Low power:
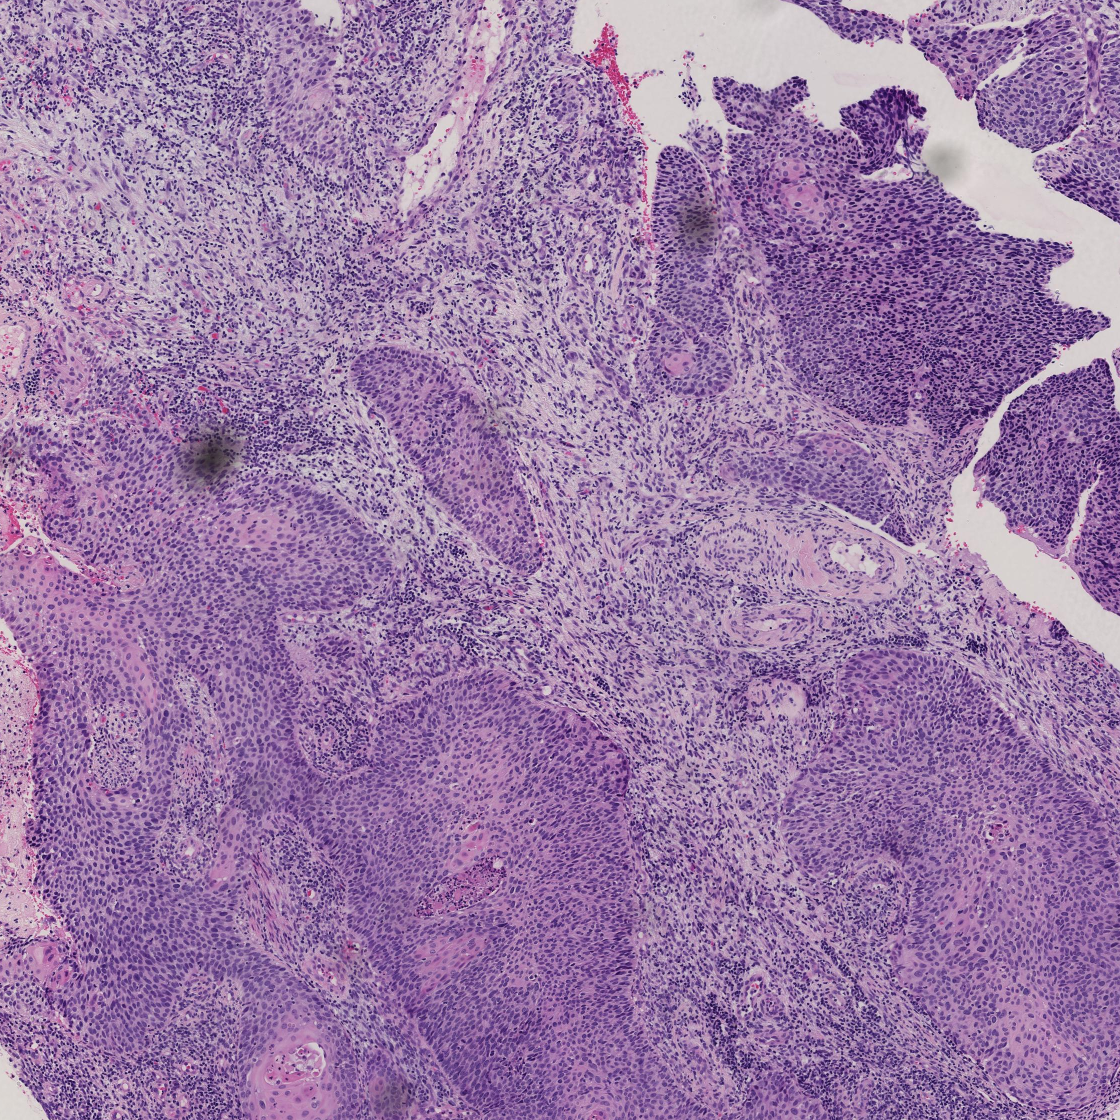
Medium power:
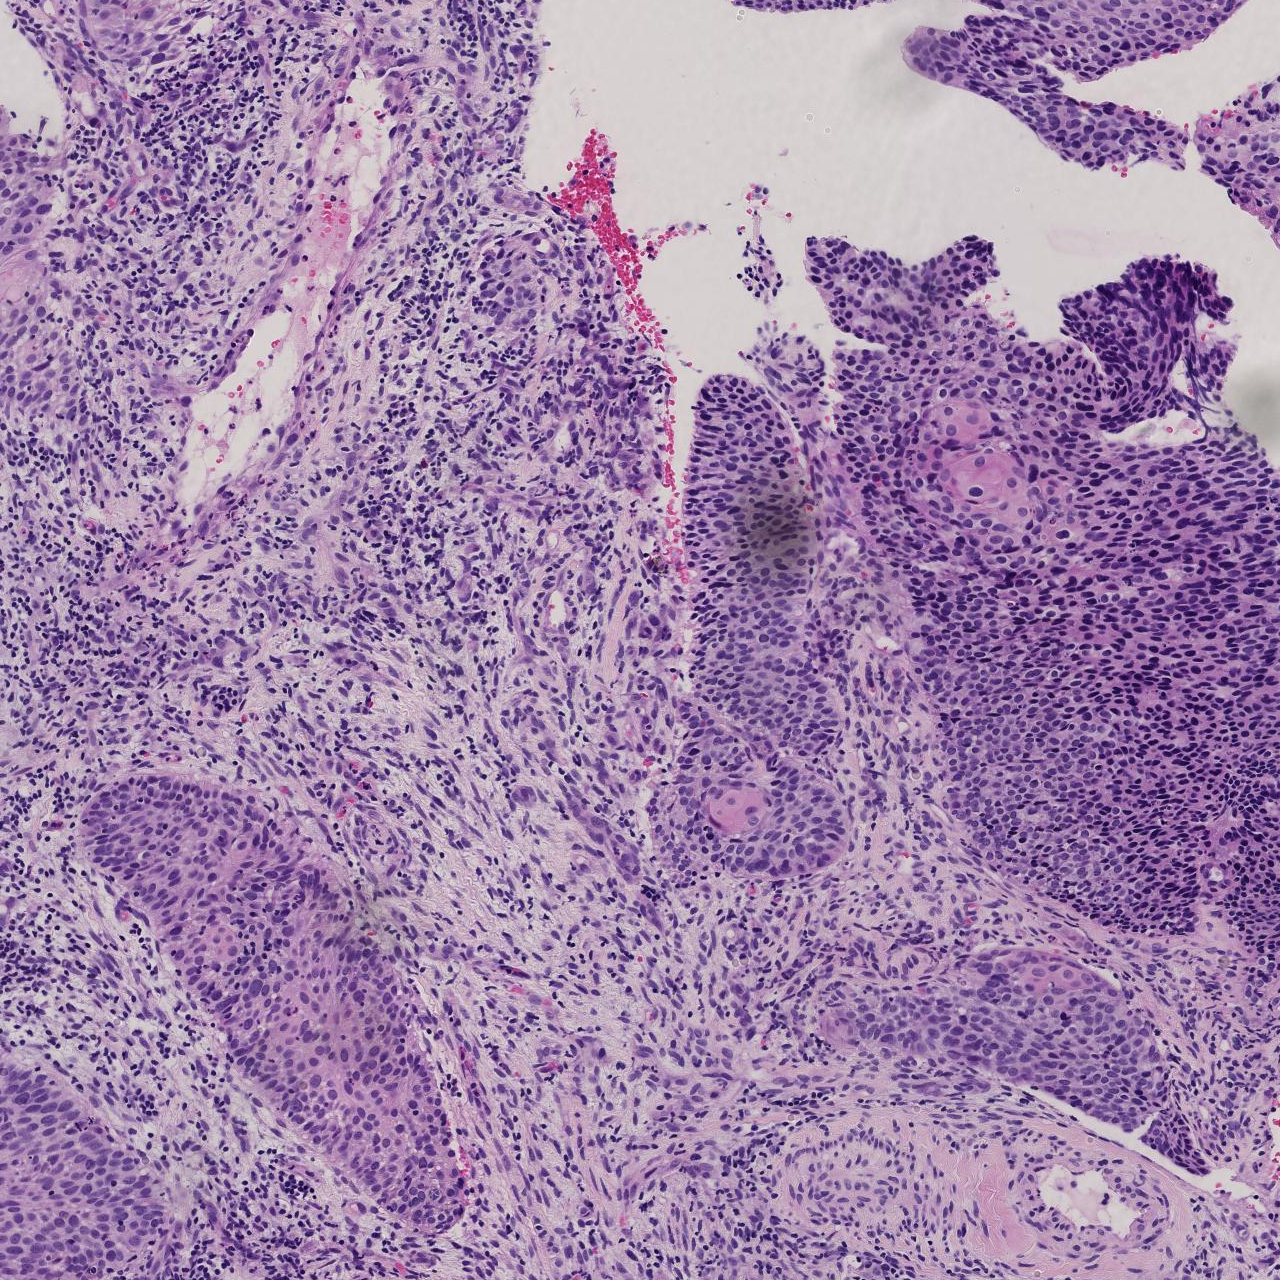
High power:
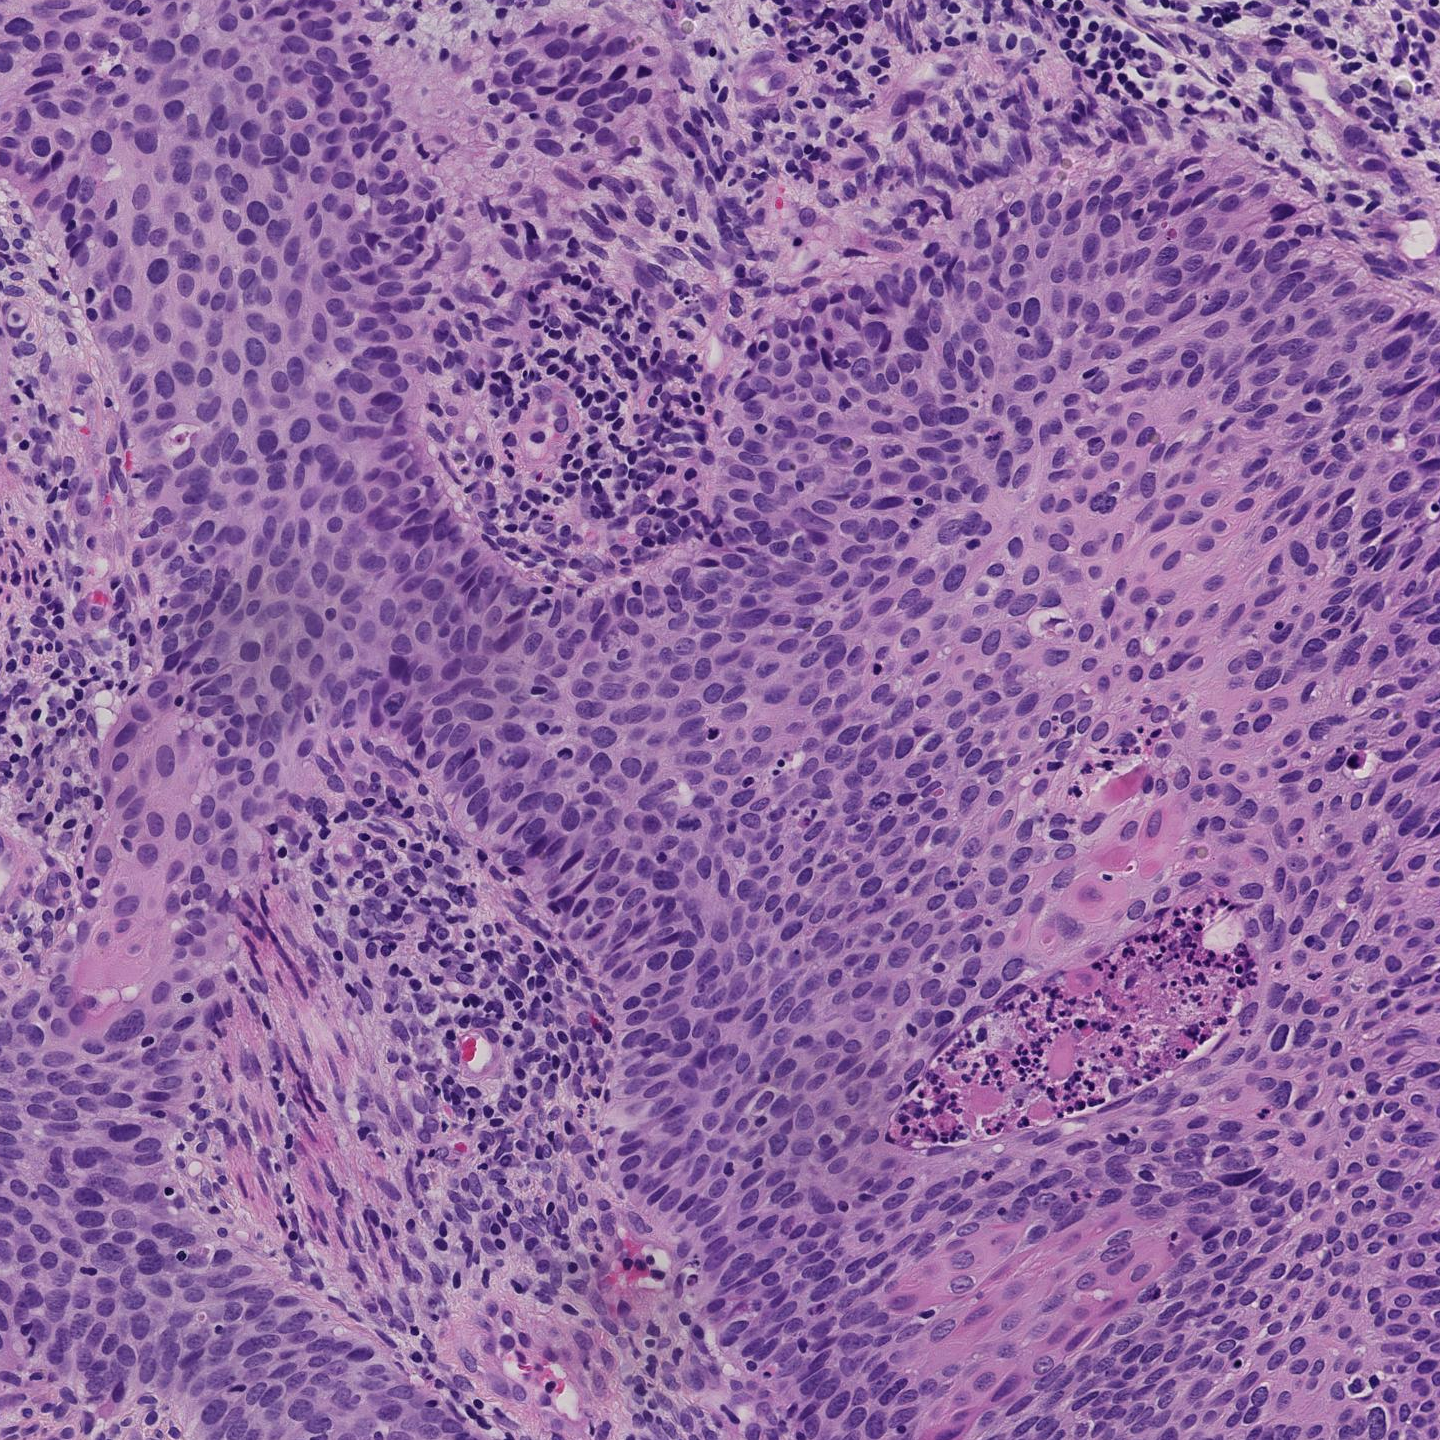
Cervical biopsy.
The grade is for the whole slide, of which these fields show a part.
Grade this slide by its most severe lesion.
Most severe finding on the slide: invasive cancer (squamous carcinoma).